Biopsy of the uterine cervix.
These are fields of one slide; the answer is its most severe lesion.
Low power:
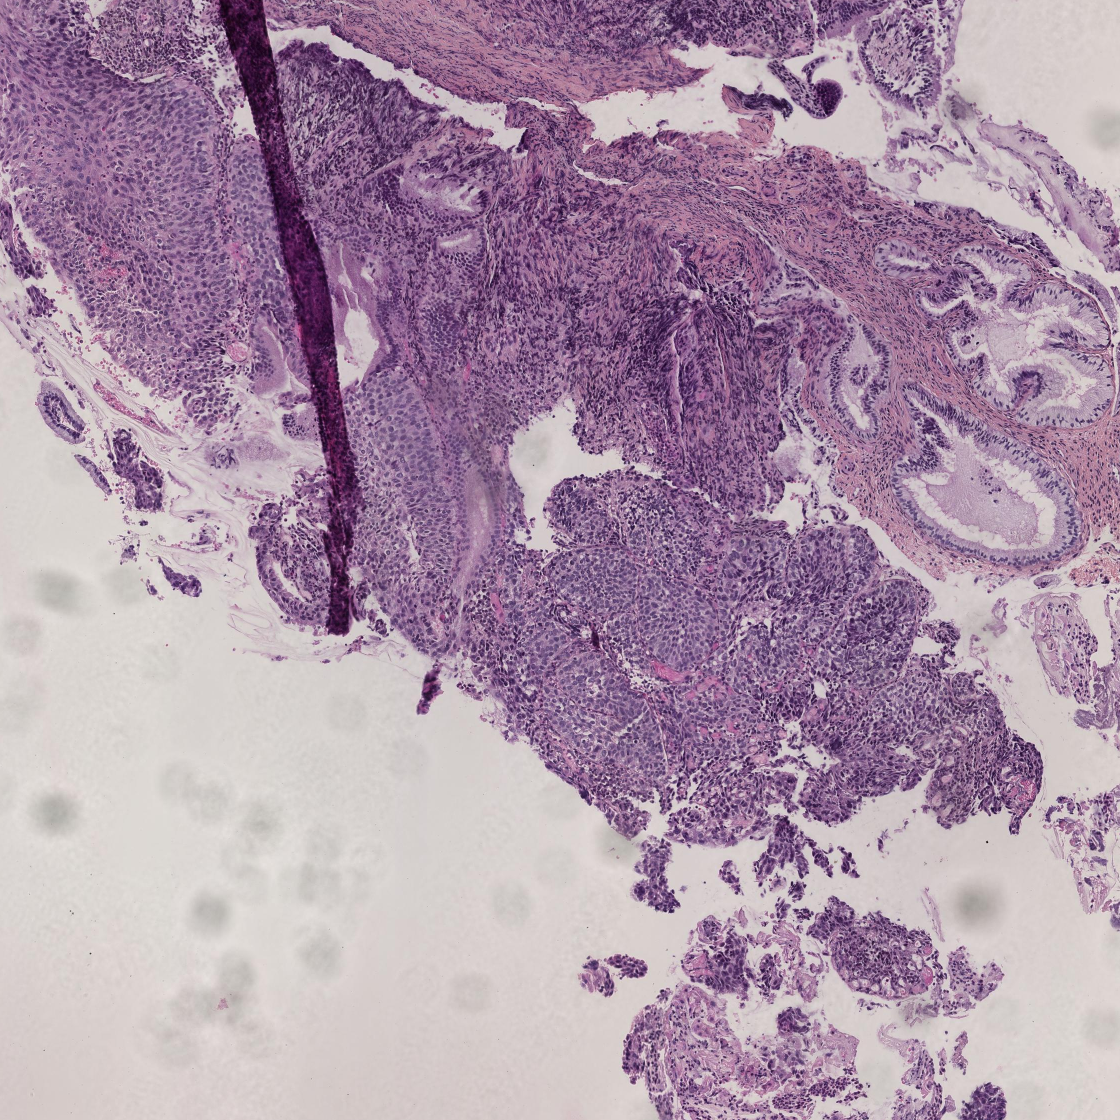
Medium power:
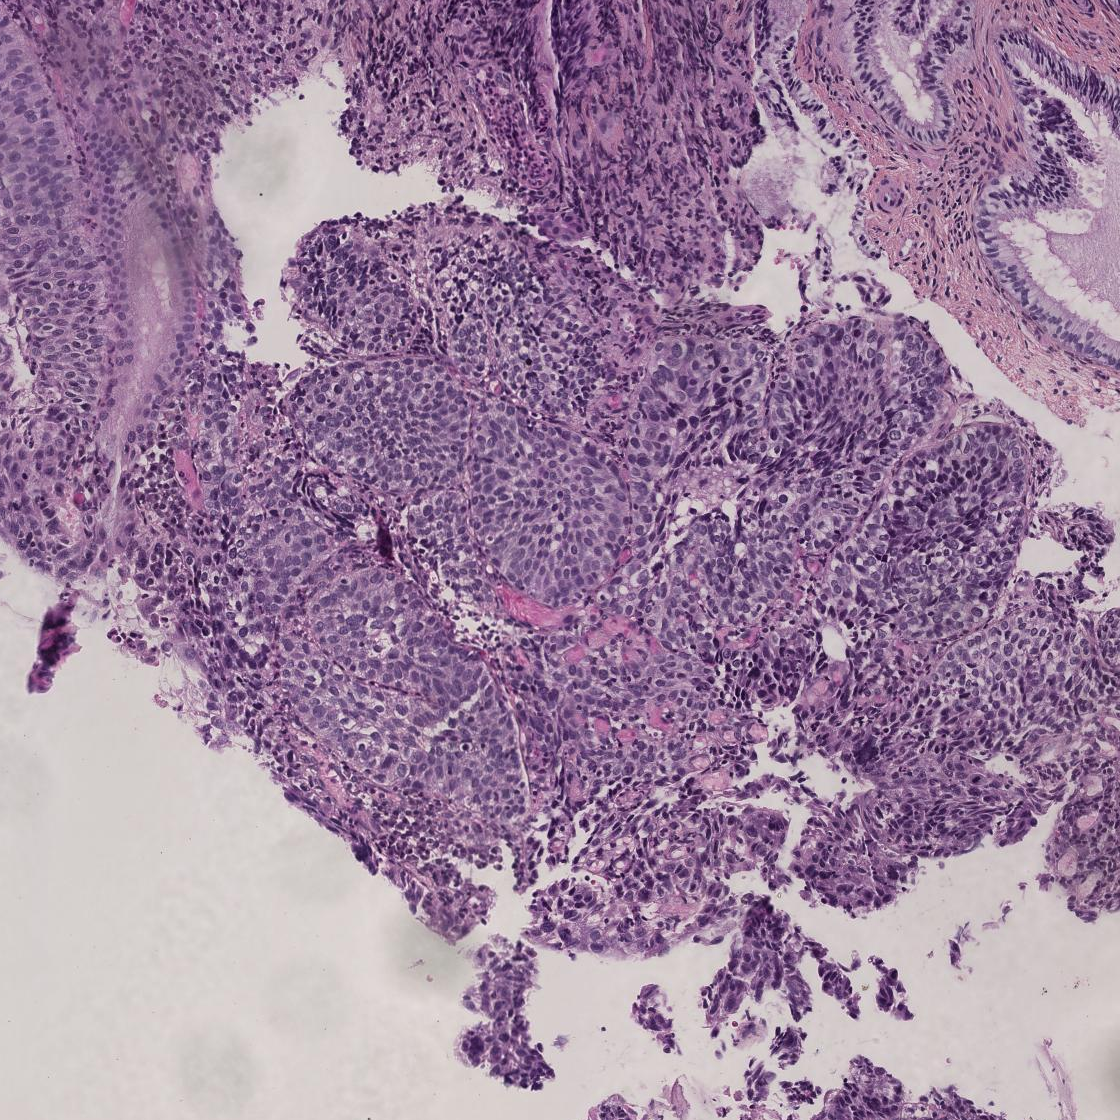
High-grade squamous intraepithelial lesion.